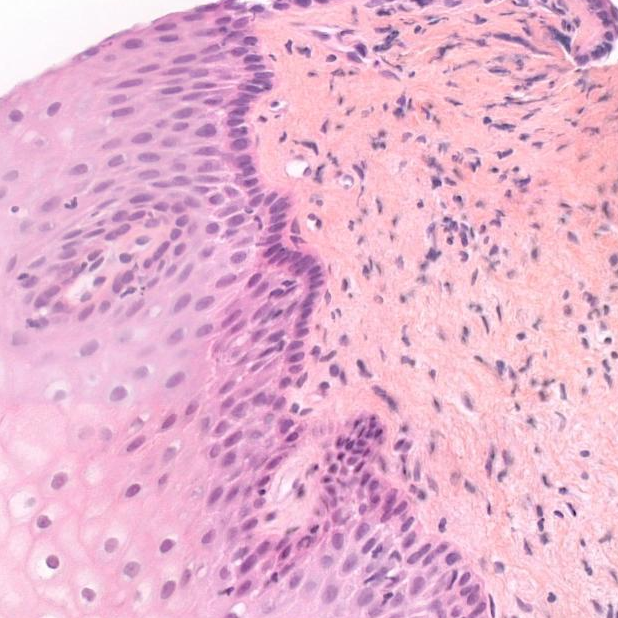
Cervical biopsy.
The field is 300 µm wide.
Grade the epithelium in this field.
Benign.